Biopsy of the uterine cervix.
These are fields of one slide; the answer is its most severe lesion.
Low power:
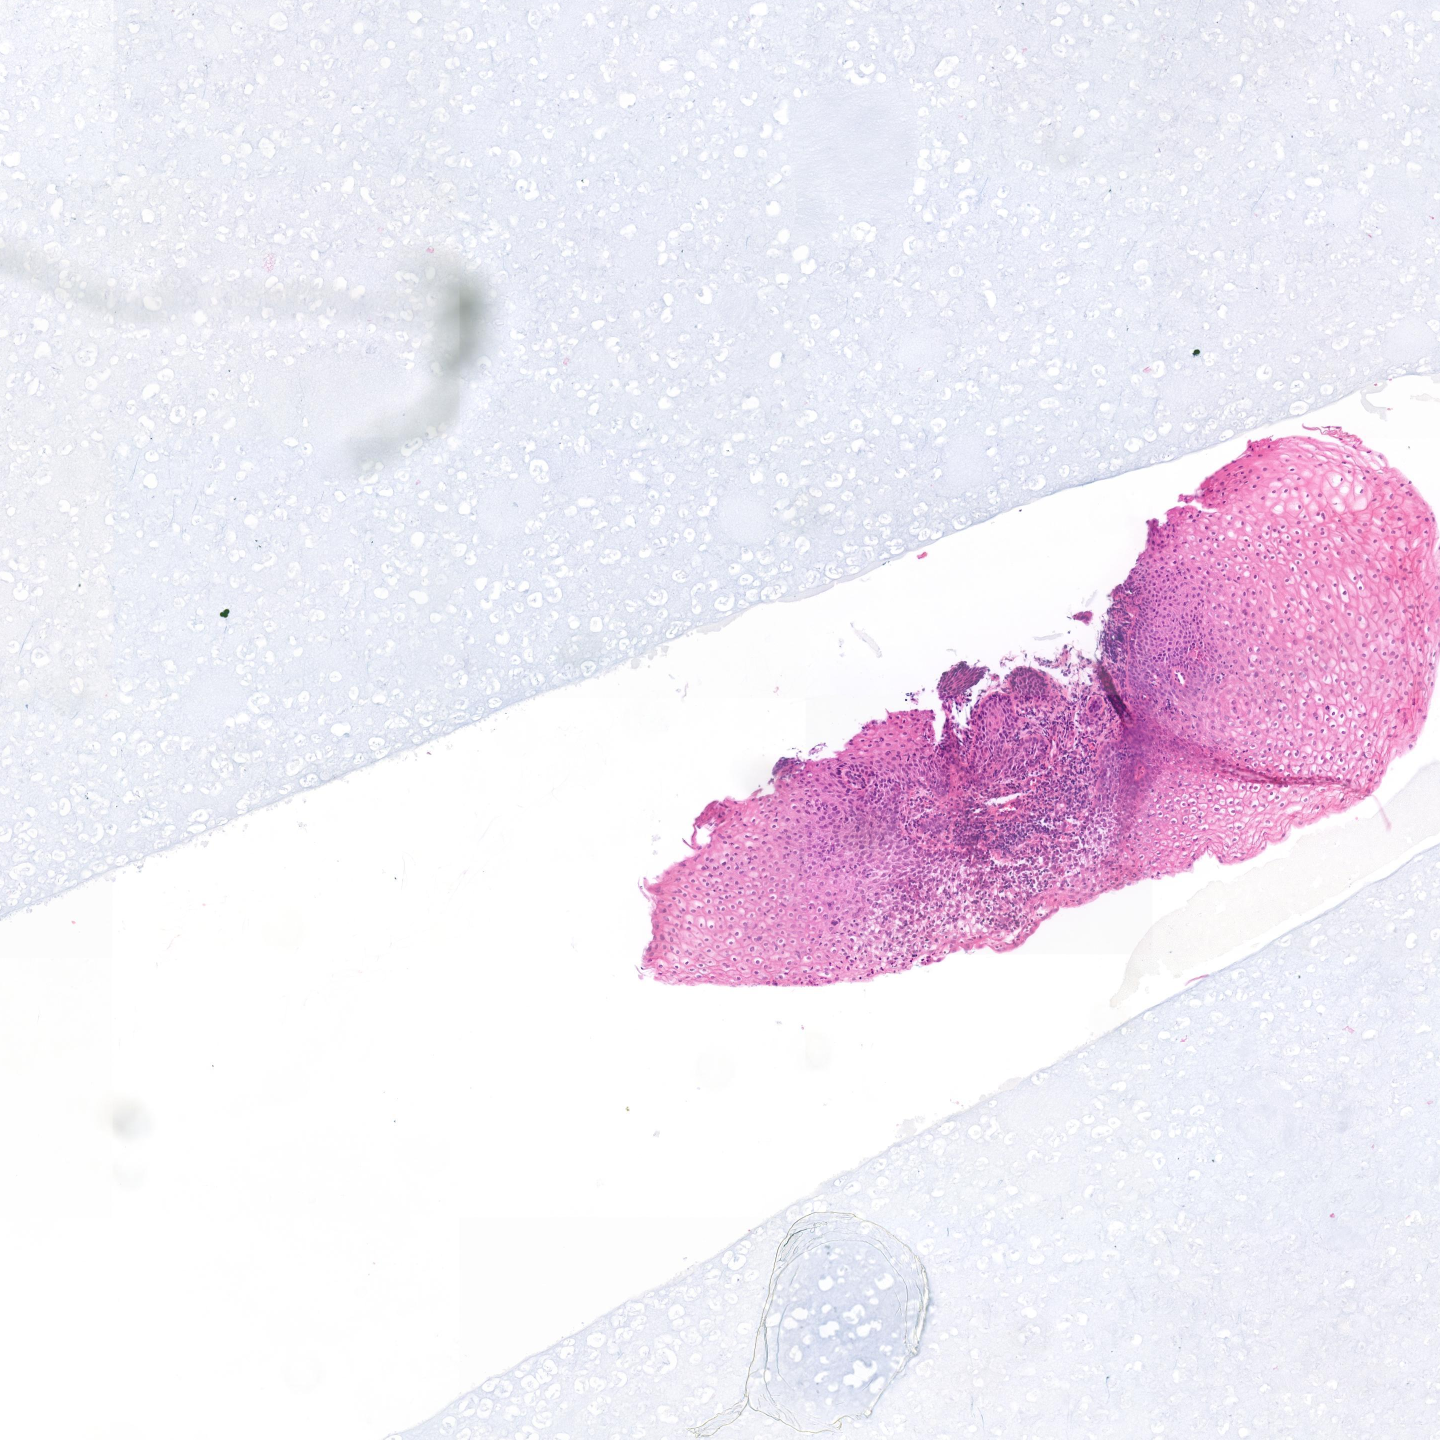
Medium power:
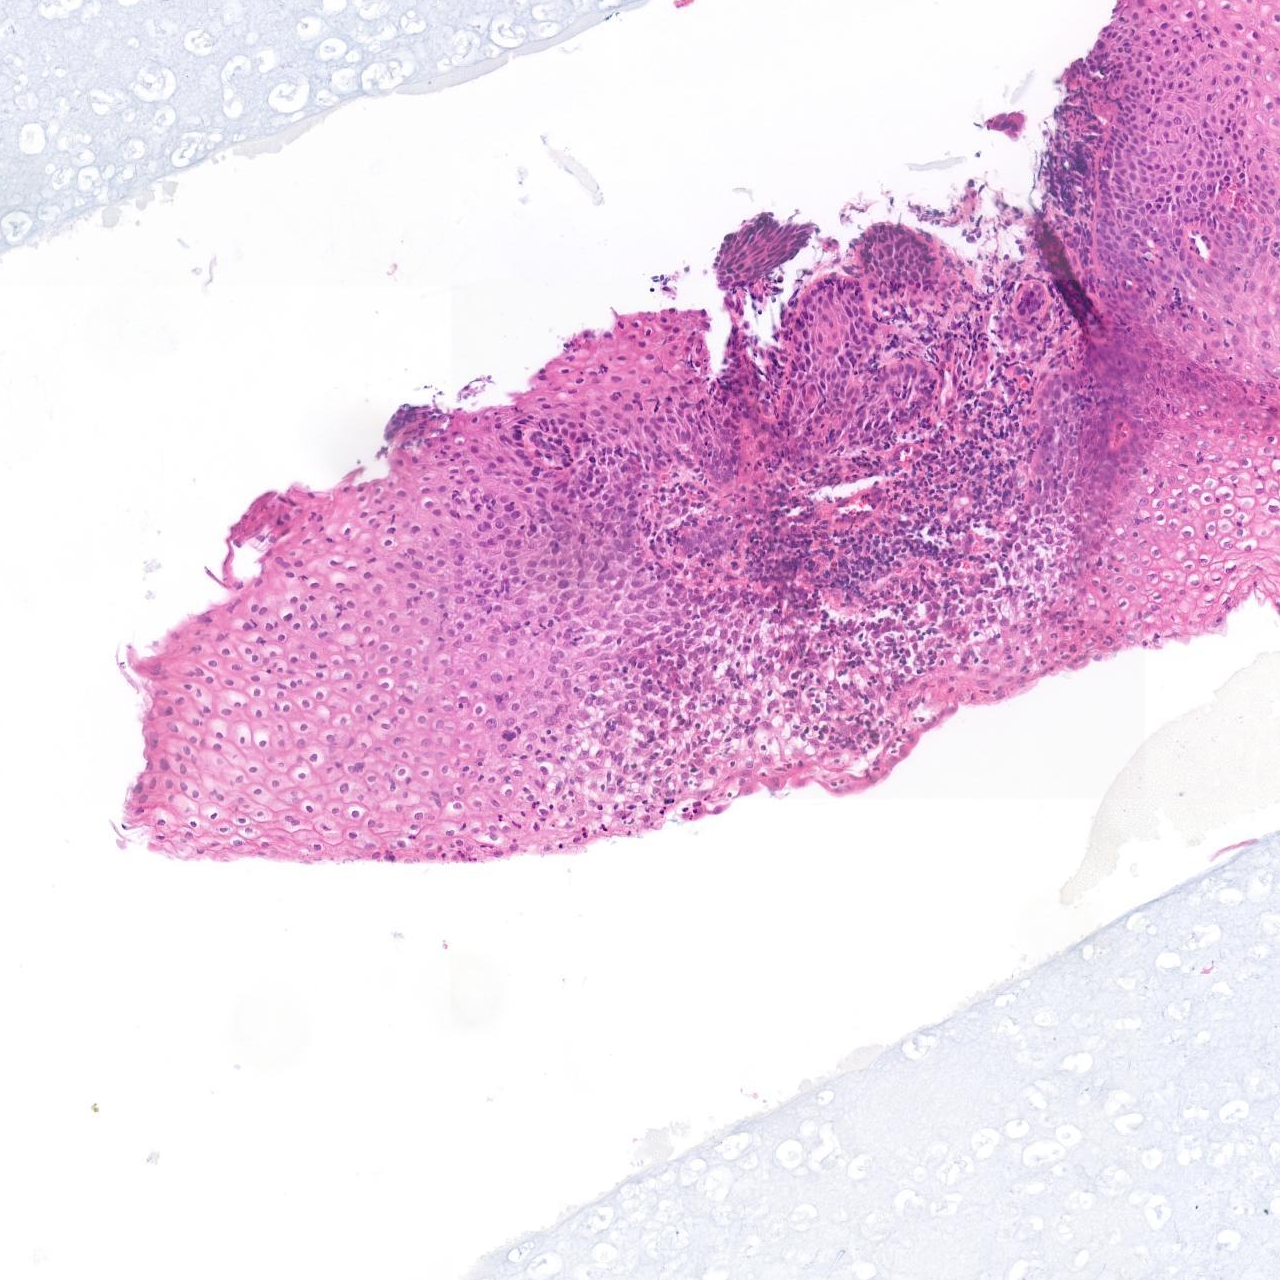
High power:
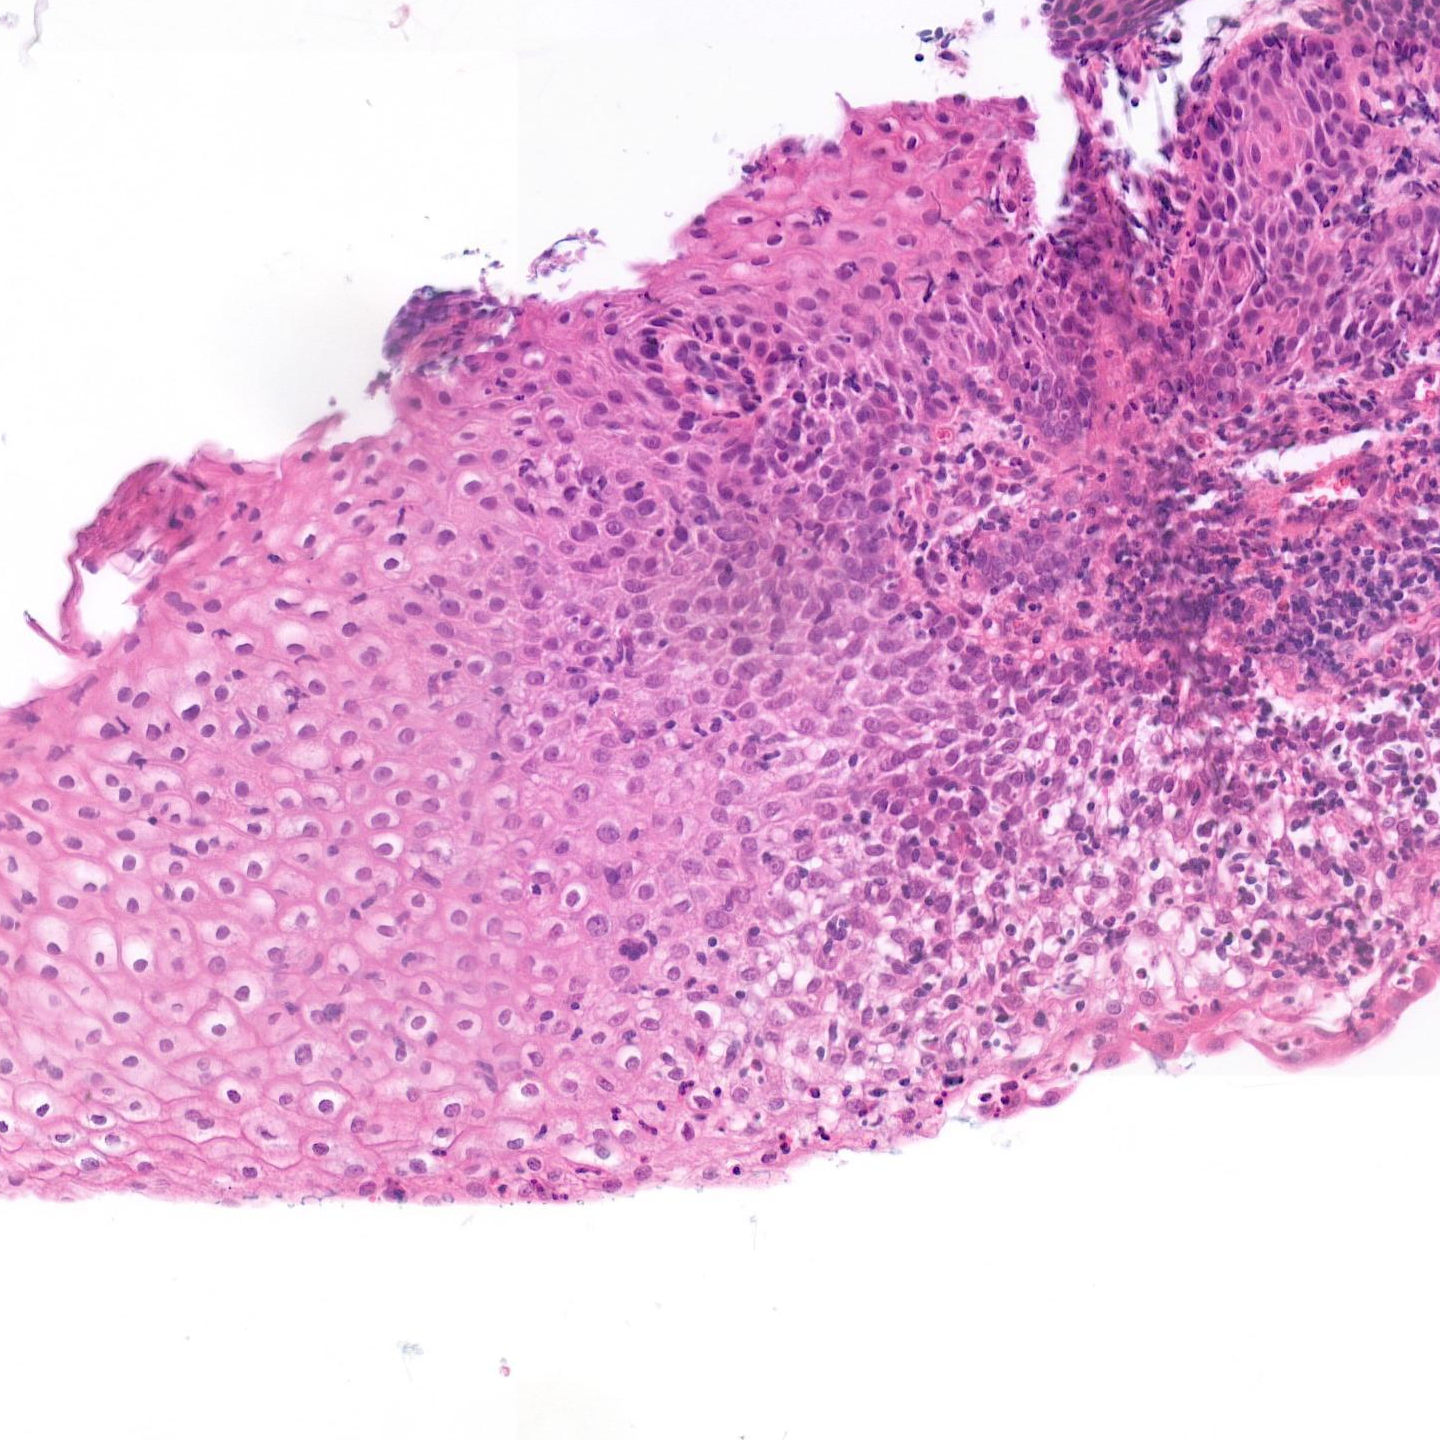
Most severe finding on the slide: low-grade squamous intraepithelial lesion.